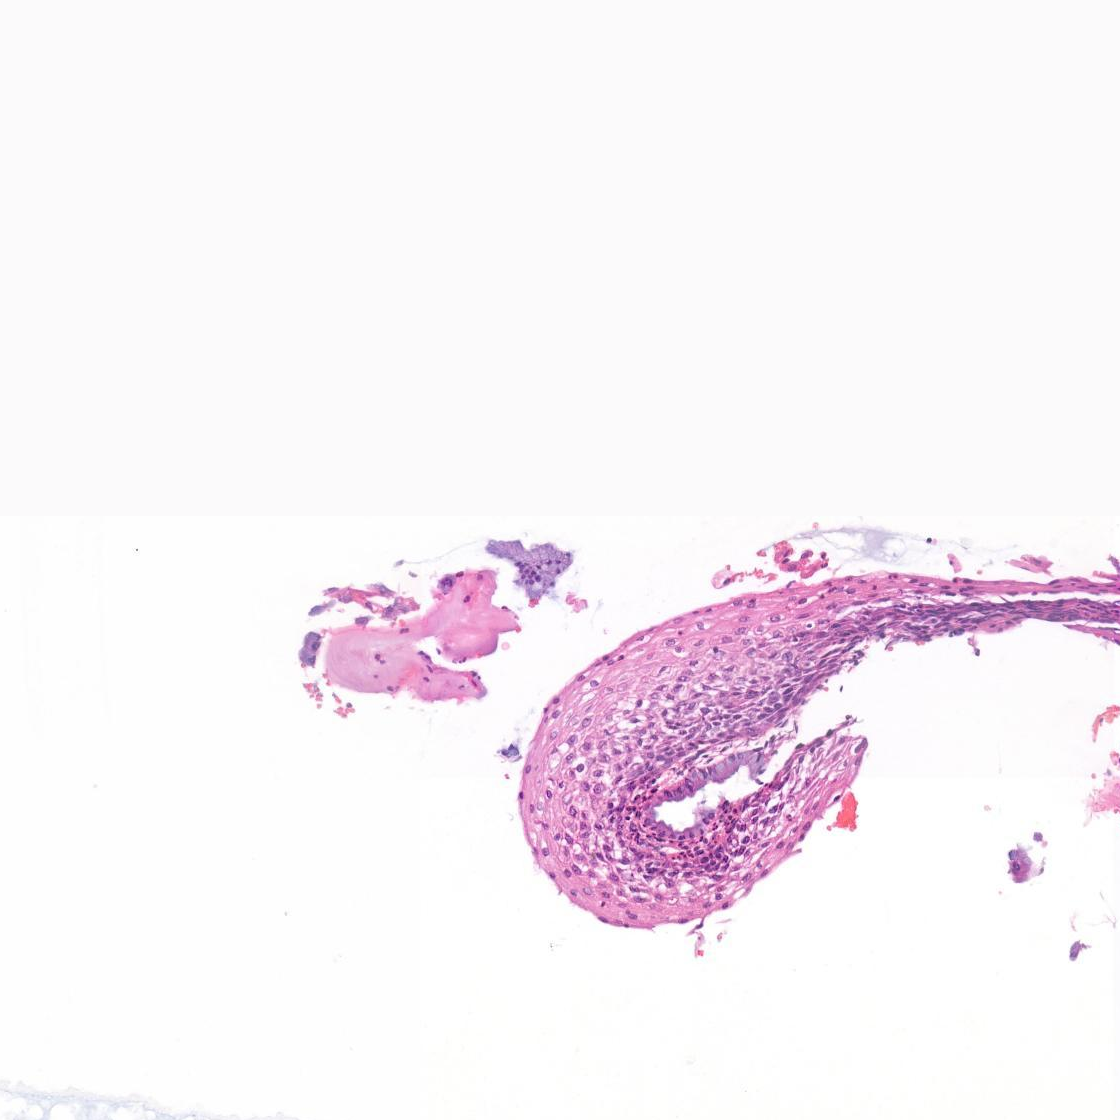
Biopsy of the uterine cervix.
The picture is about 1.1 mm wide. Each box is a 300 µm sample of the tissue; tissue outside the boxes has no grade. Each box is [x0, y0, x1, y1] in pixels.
LSIL (low-grade squamous intraepithelial lesion): [566, 590, 875, 899]